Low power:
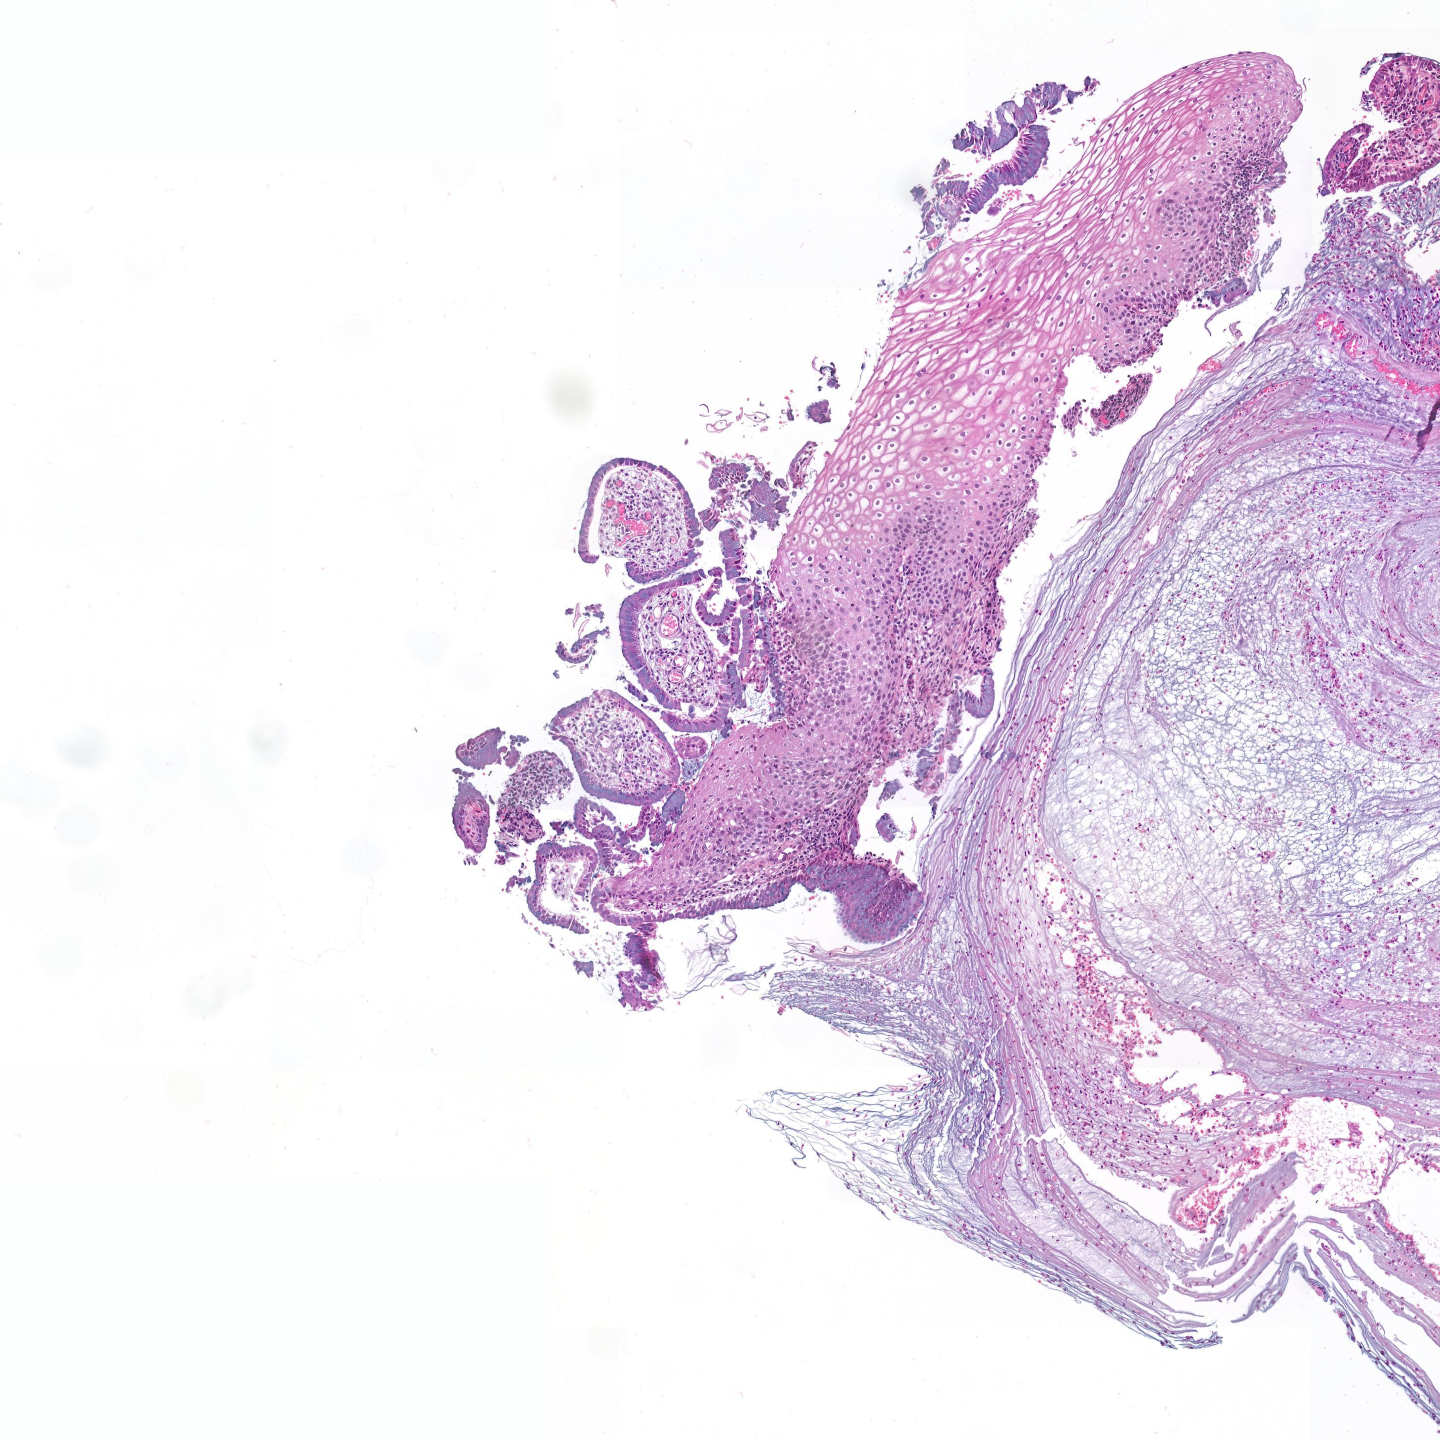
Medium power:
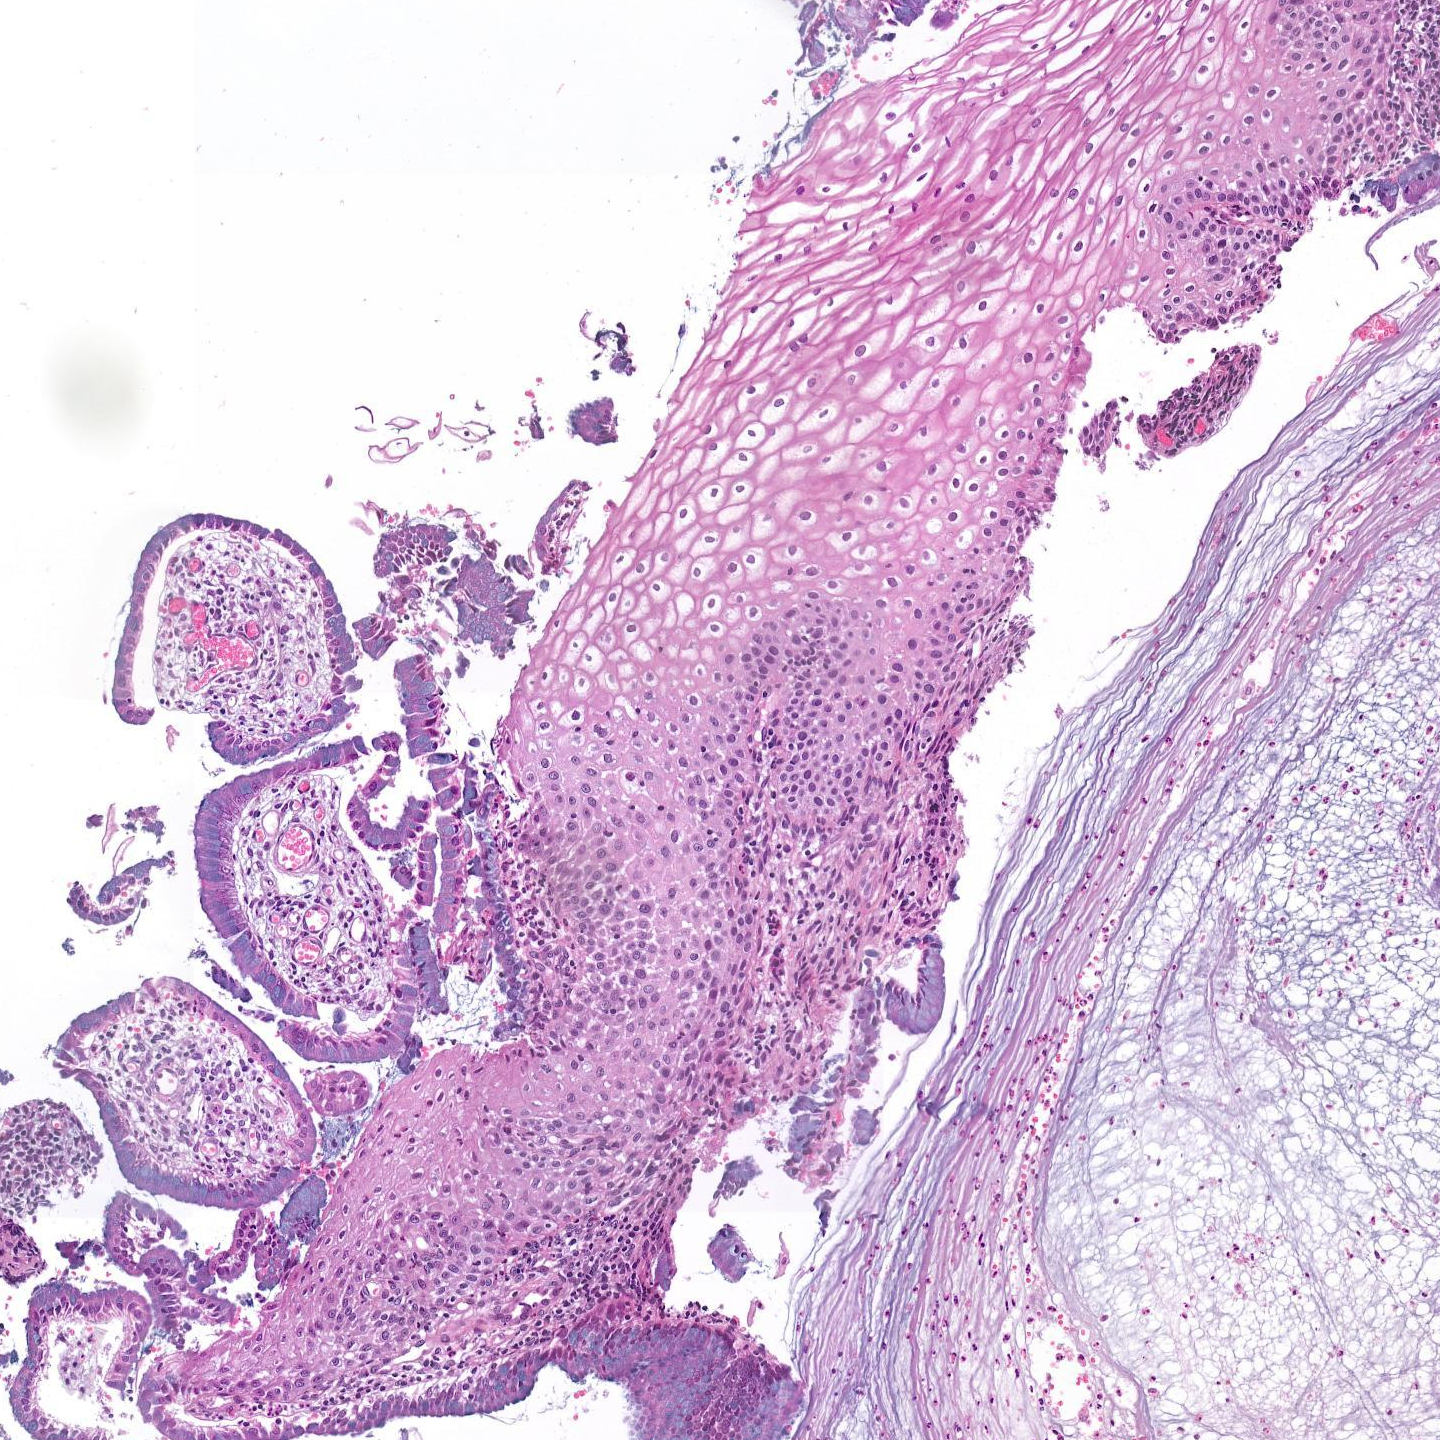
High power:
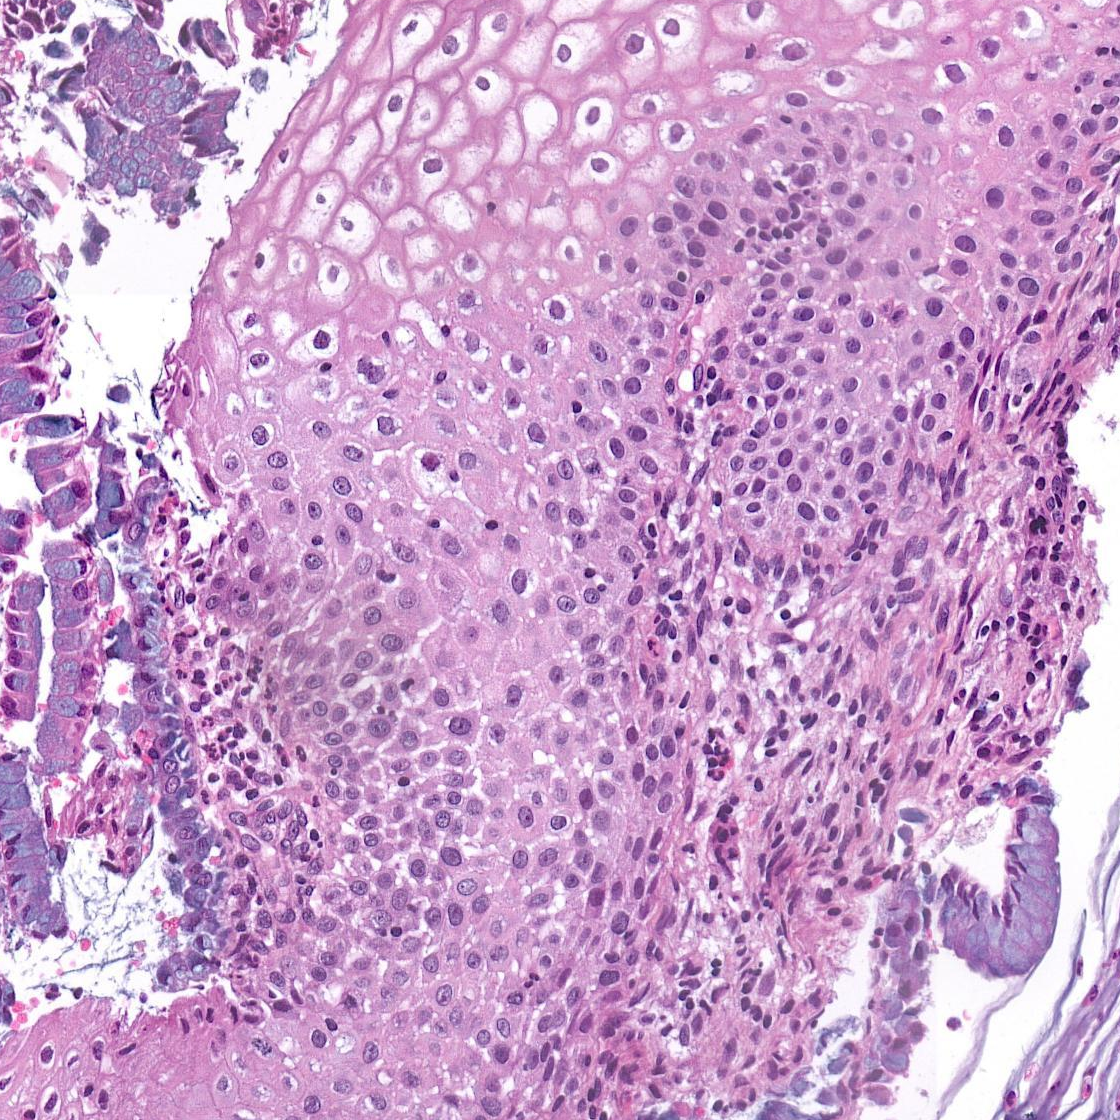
Biopsy of the uterine cervix.
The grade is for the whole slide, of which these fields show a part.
Low-grade squamous intraepithelial lesion.